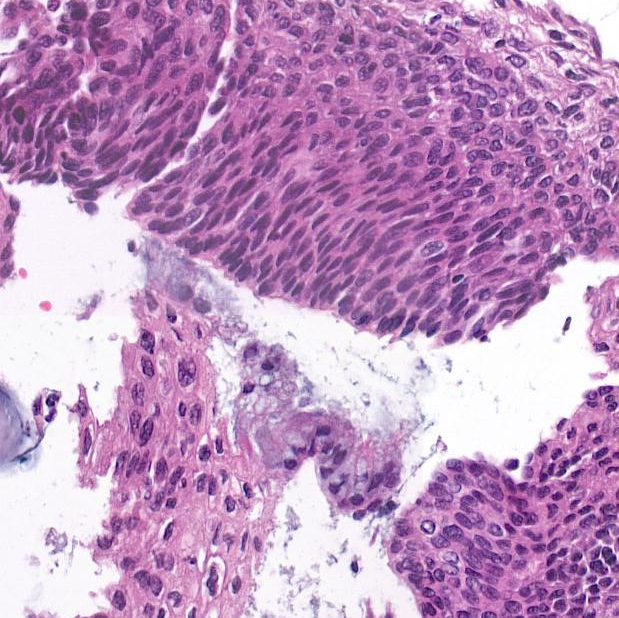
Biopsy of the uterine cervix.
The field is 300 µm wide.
HSIL (high-grade squamous intraepithelial lesion).